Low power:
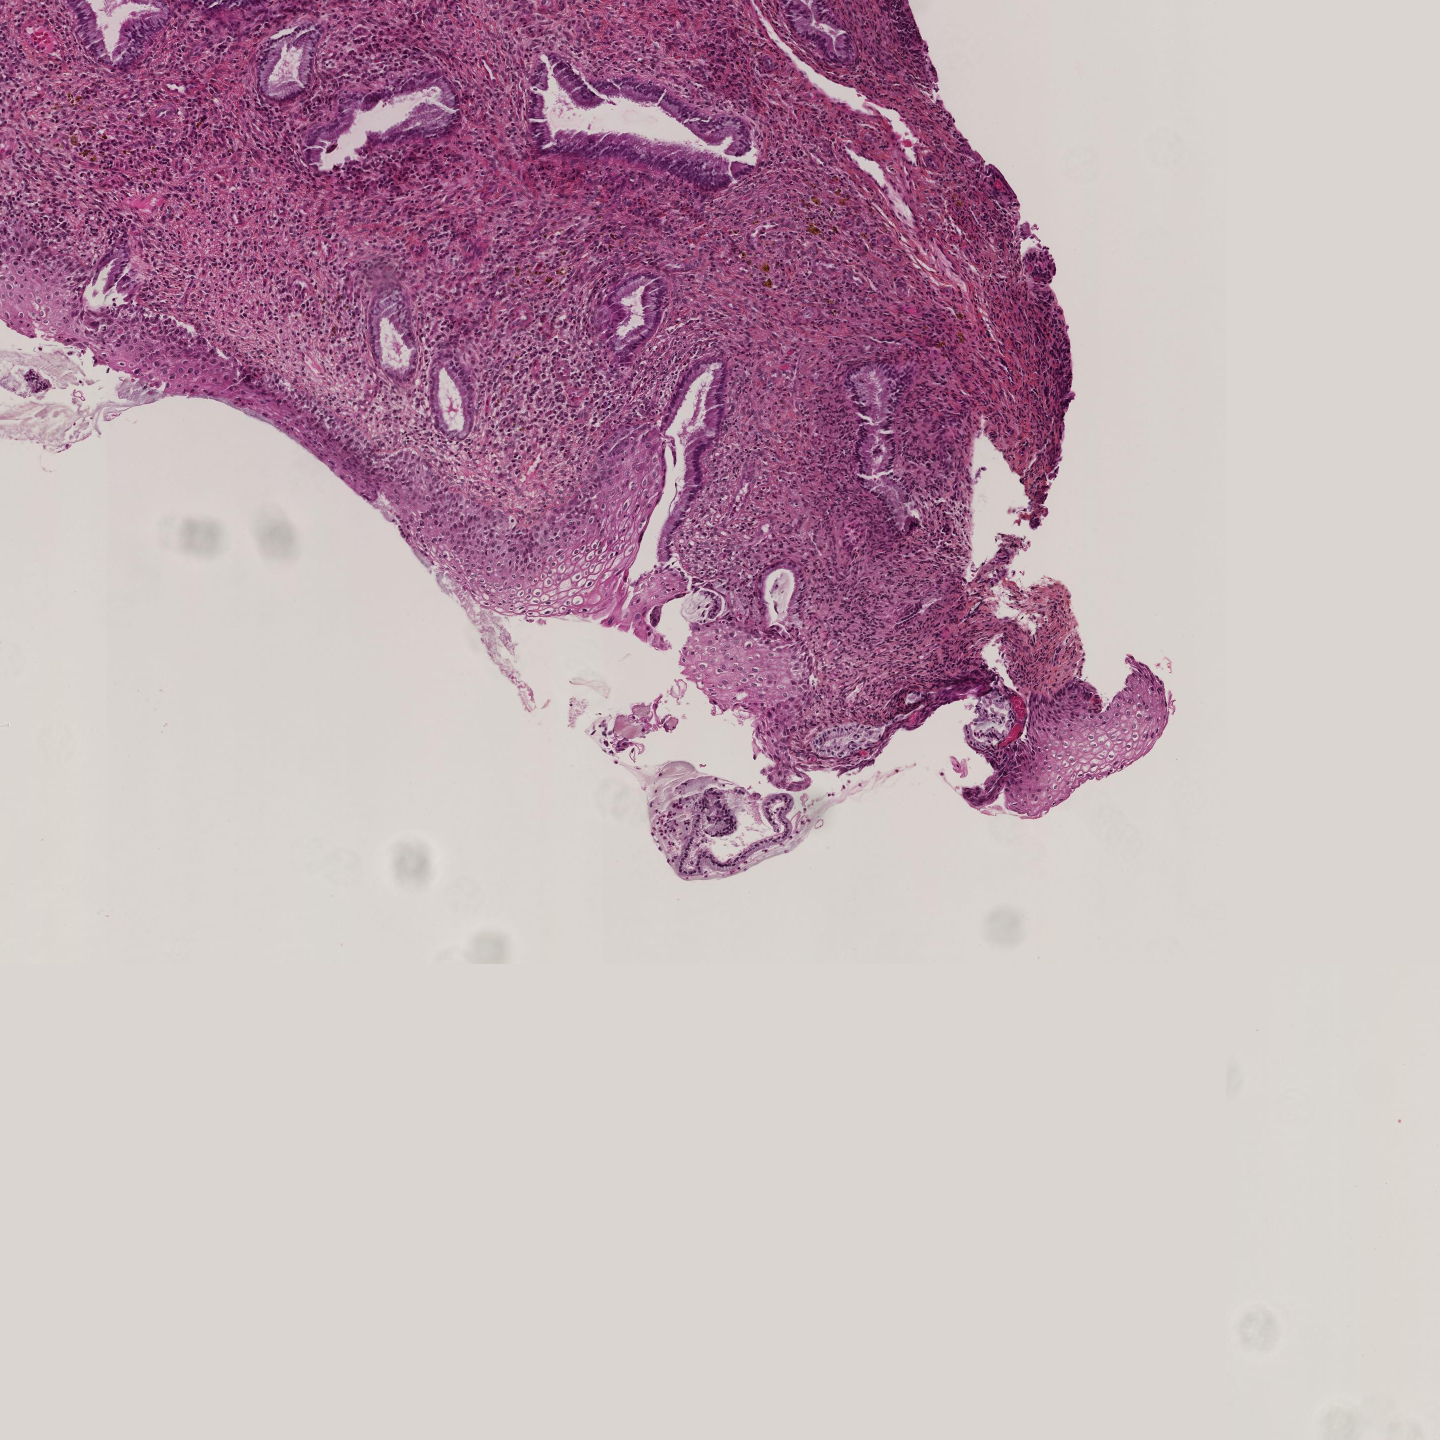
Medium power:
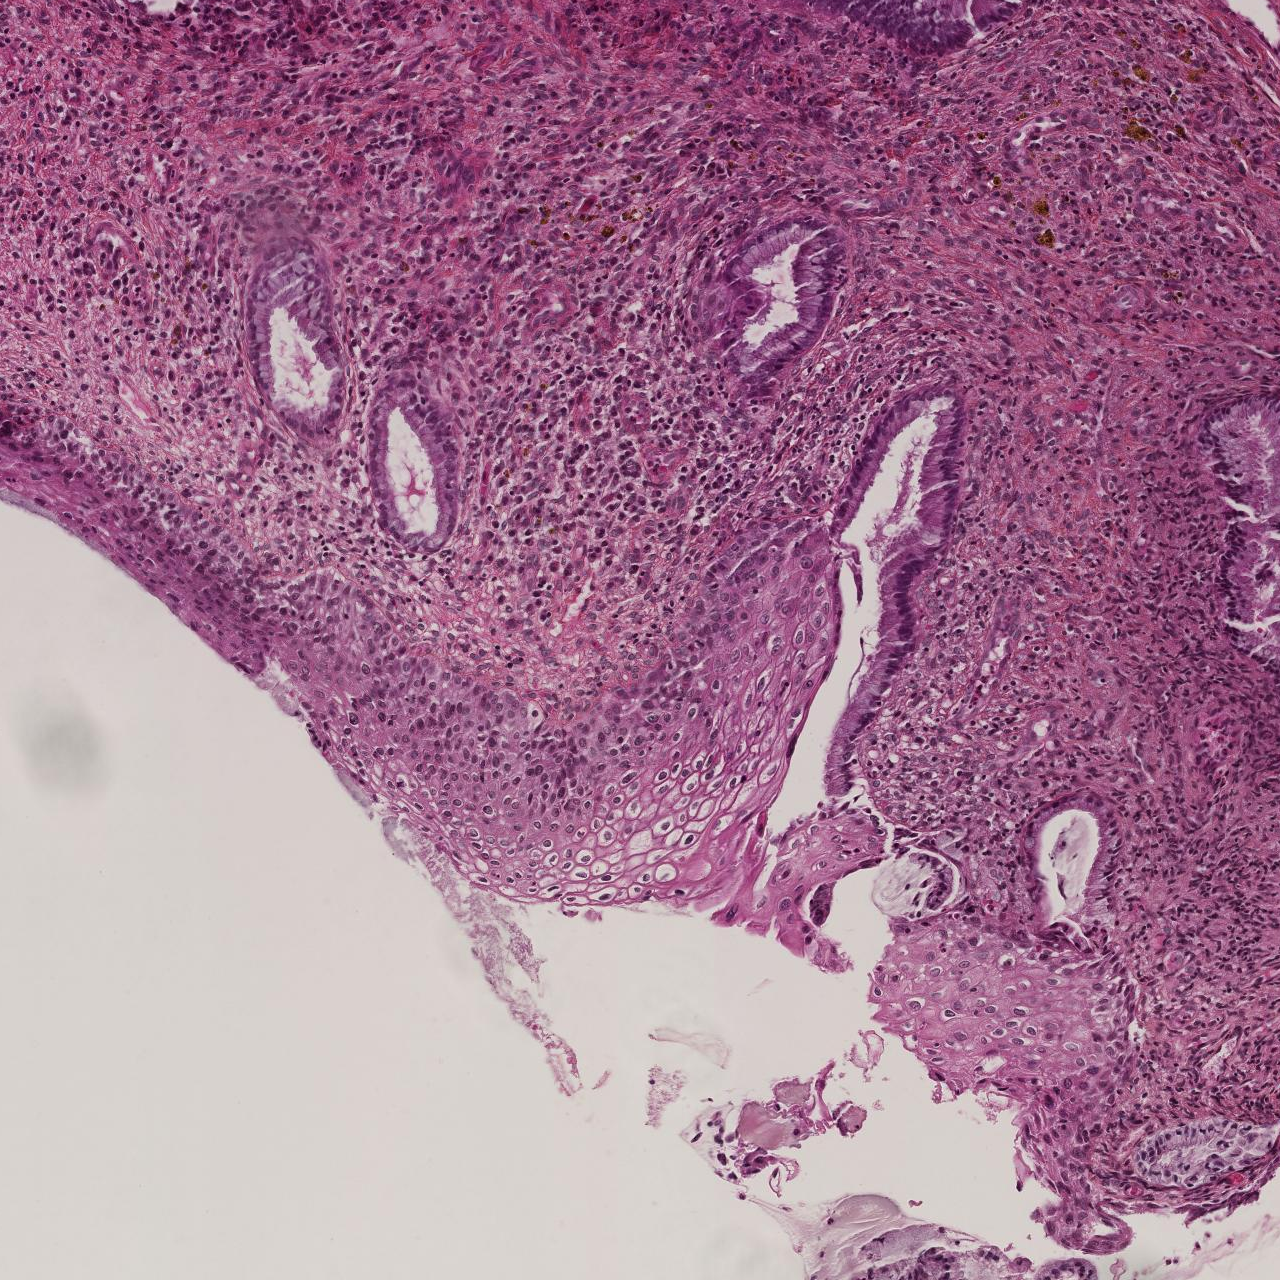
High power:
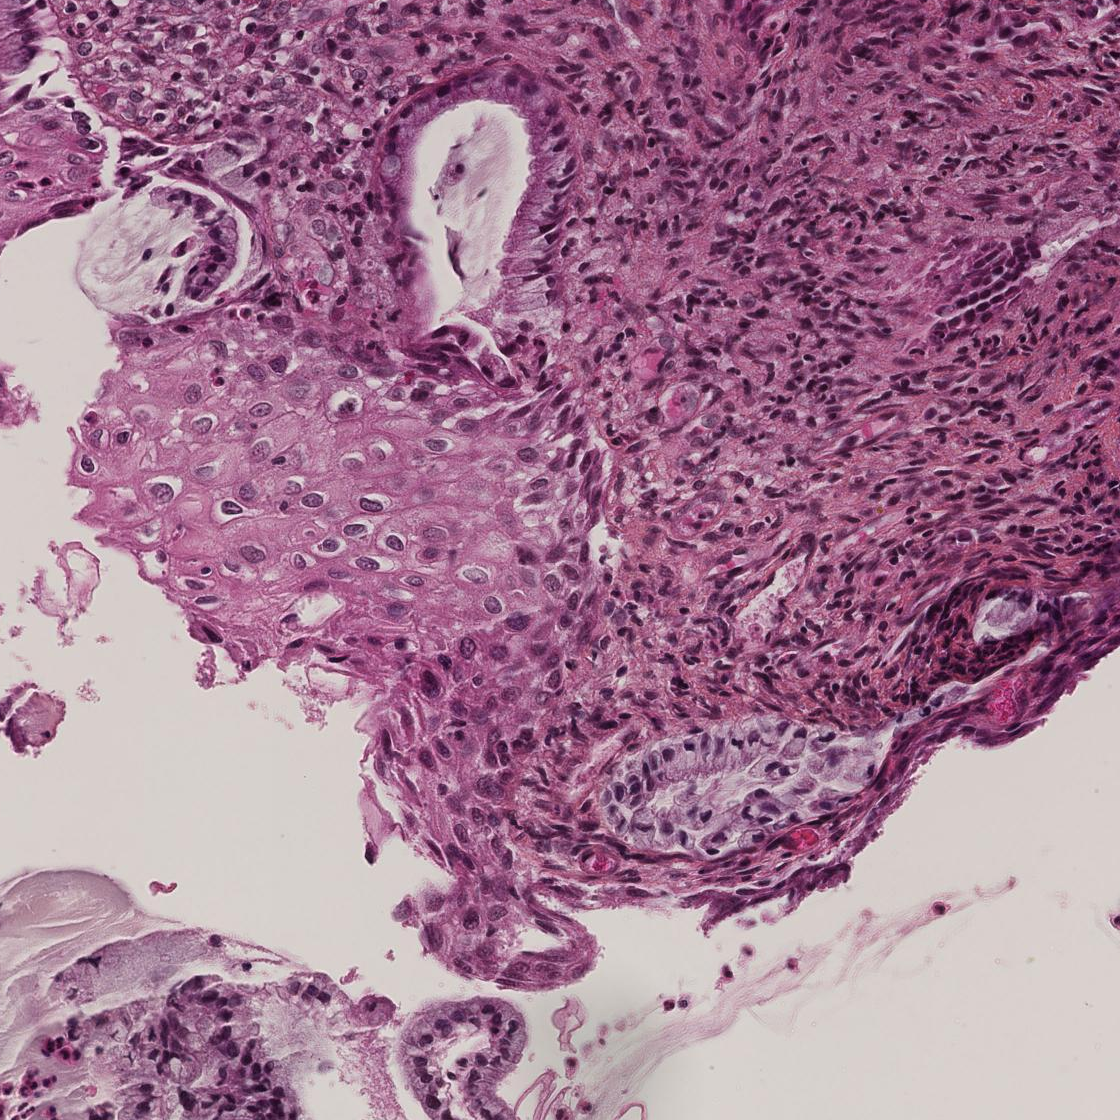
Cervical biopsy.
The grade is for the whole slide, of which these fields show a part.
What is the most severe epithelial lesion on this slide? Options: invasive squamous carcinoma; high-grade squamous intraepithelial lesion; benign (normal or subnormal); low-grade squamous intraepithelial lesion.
Low-grade squamous intraepithelial lesion.